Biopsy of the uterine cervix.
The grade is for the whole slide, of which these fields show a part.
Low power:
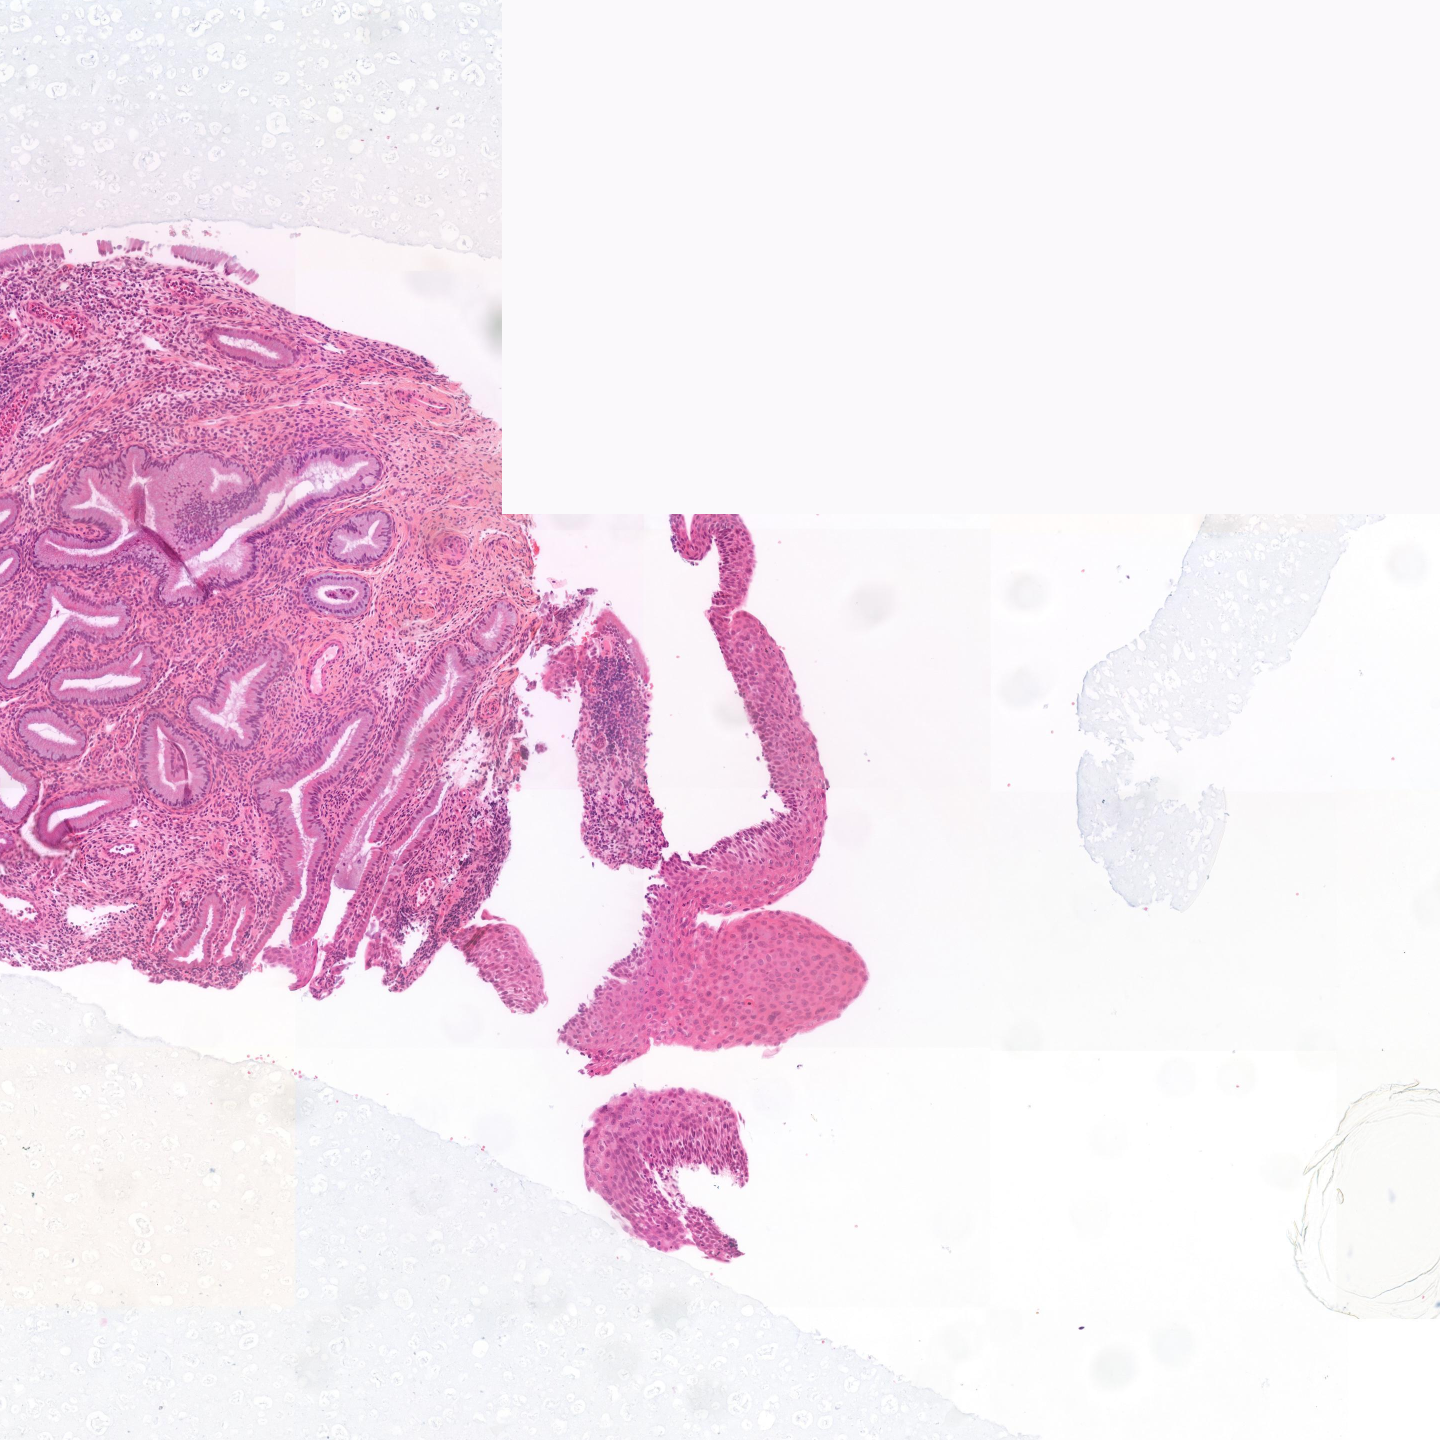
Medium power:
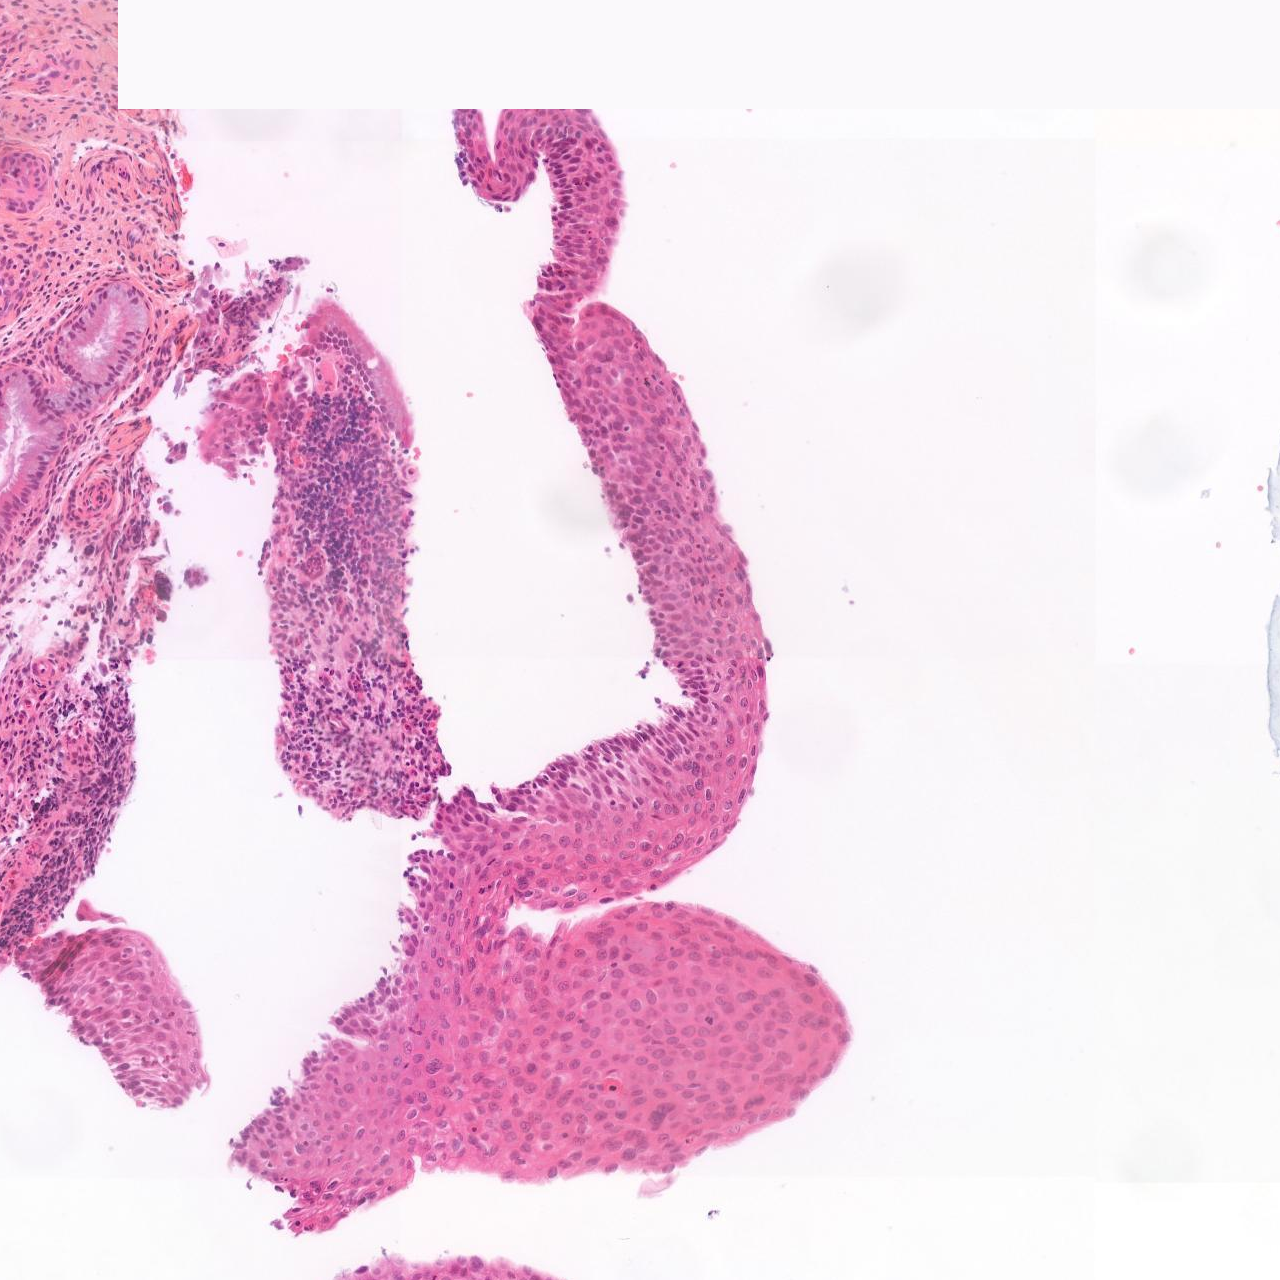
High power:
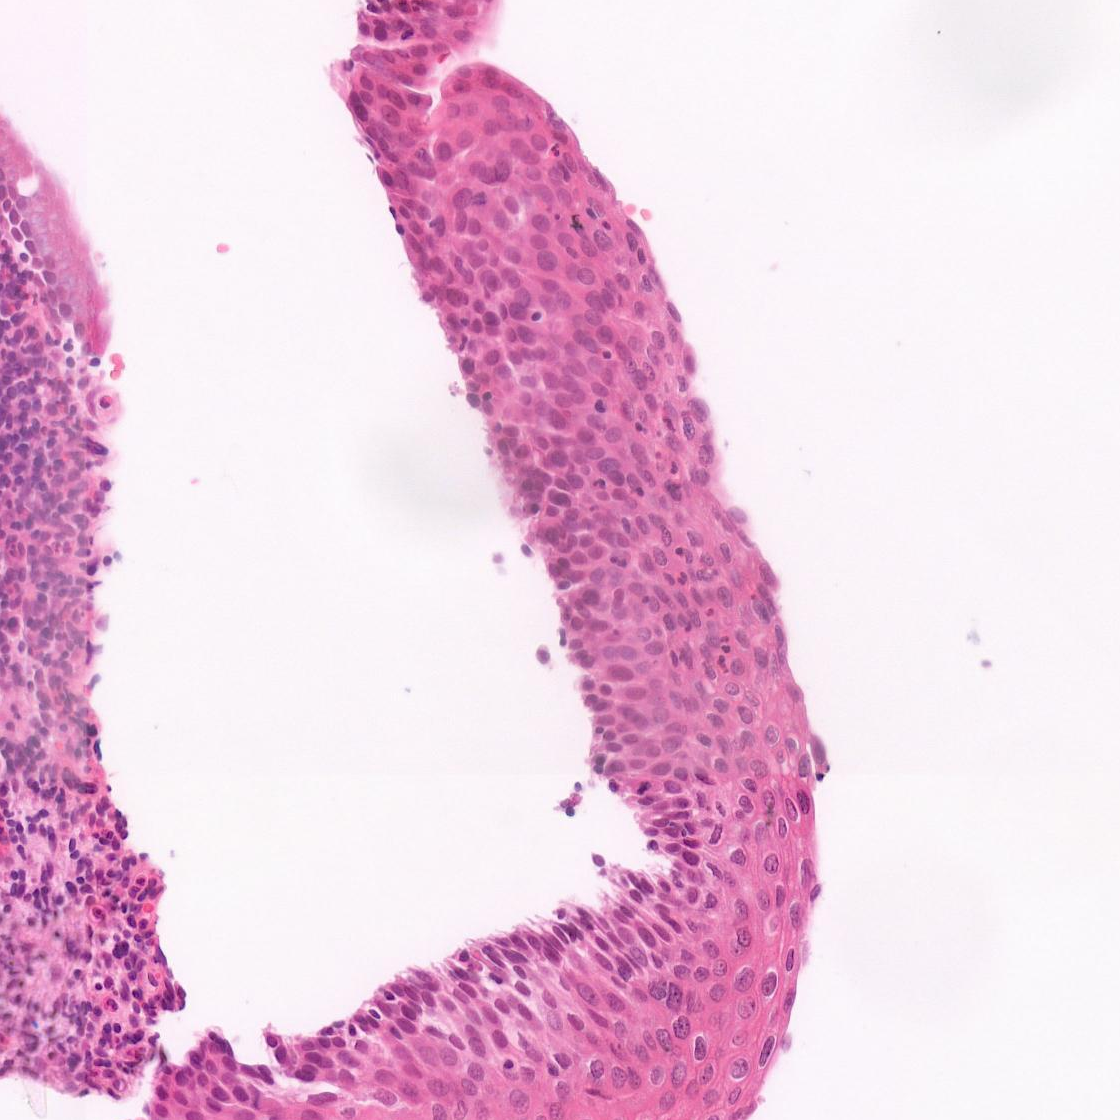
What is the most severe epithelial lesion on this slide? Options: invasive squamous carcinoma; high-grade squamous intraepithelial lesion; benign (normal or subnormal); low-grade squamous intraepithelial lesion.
High-grade squamous intraepithelial lesion.